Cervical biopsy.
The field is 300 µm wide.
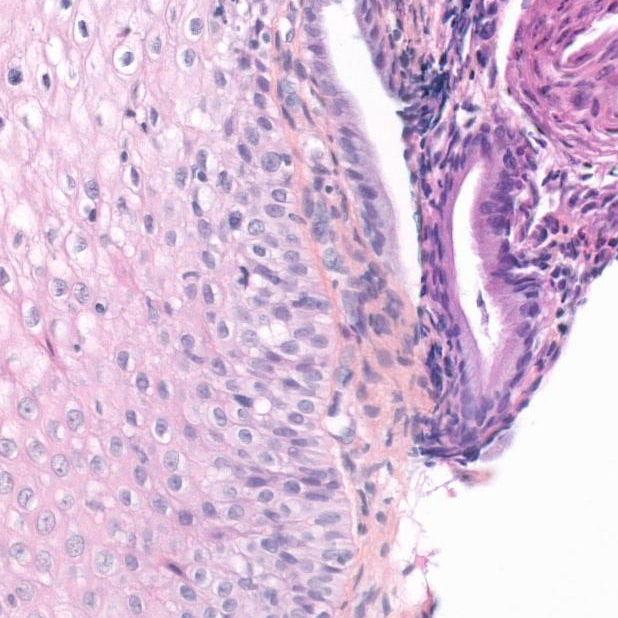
Low-grade squamous intraepithelial lesion.